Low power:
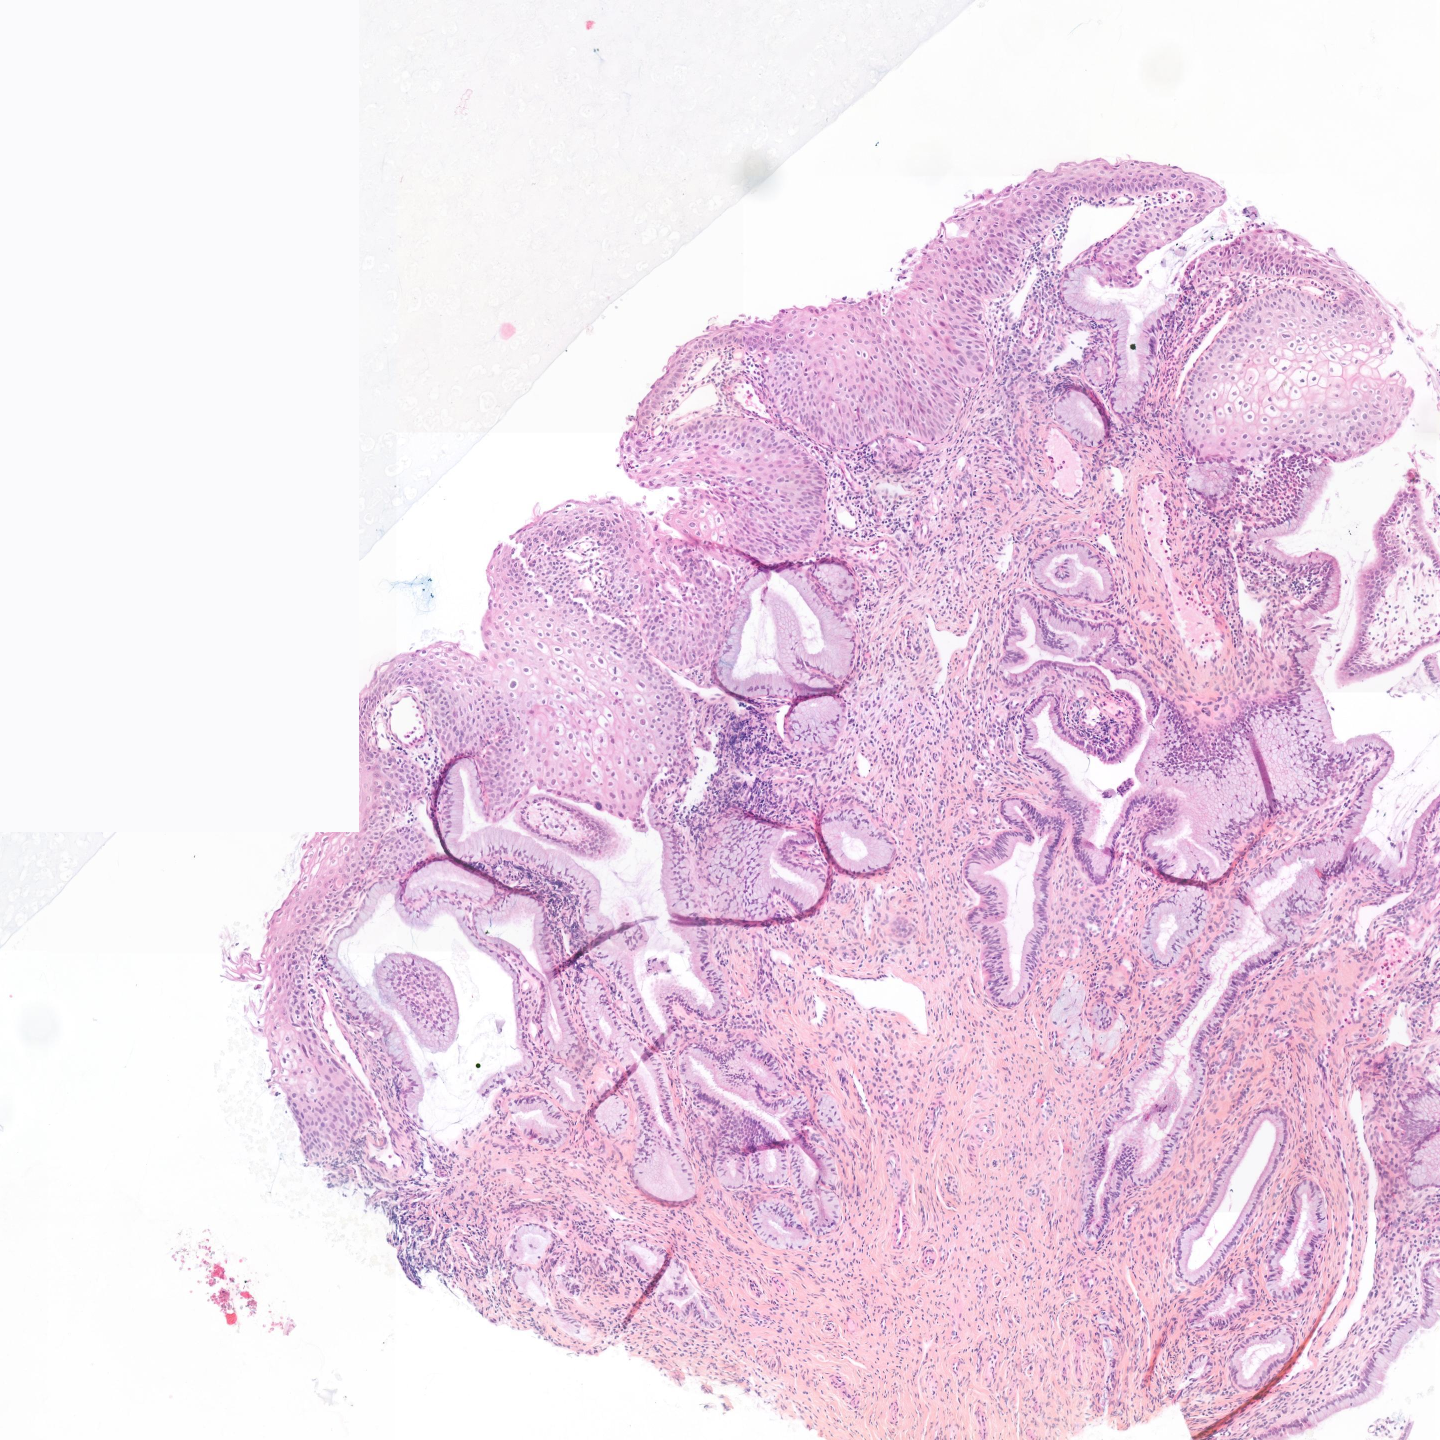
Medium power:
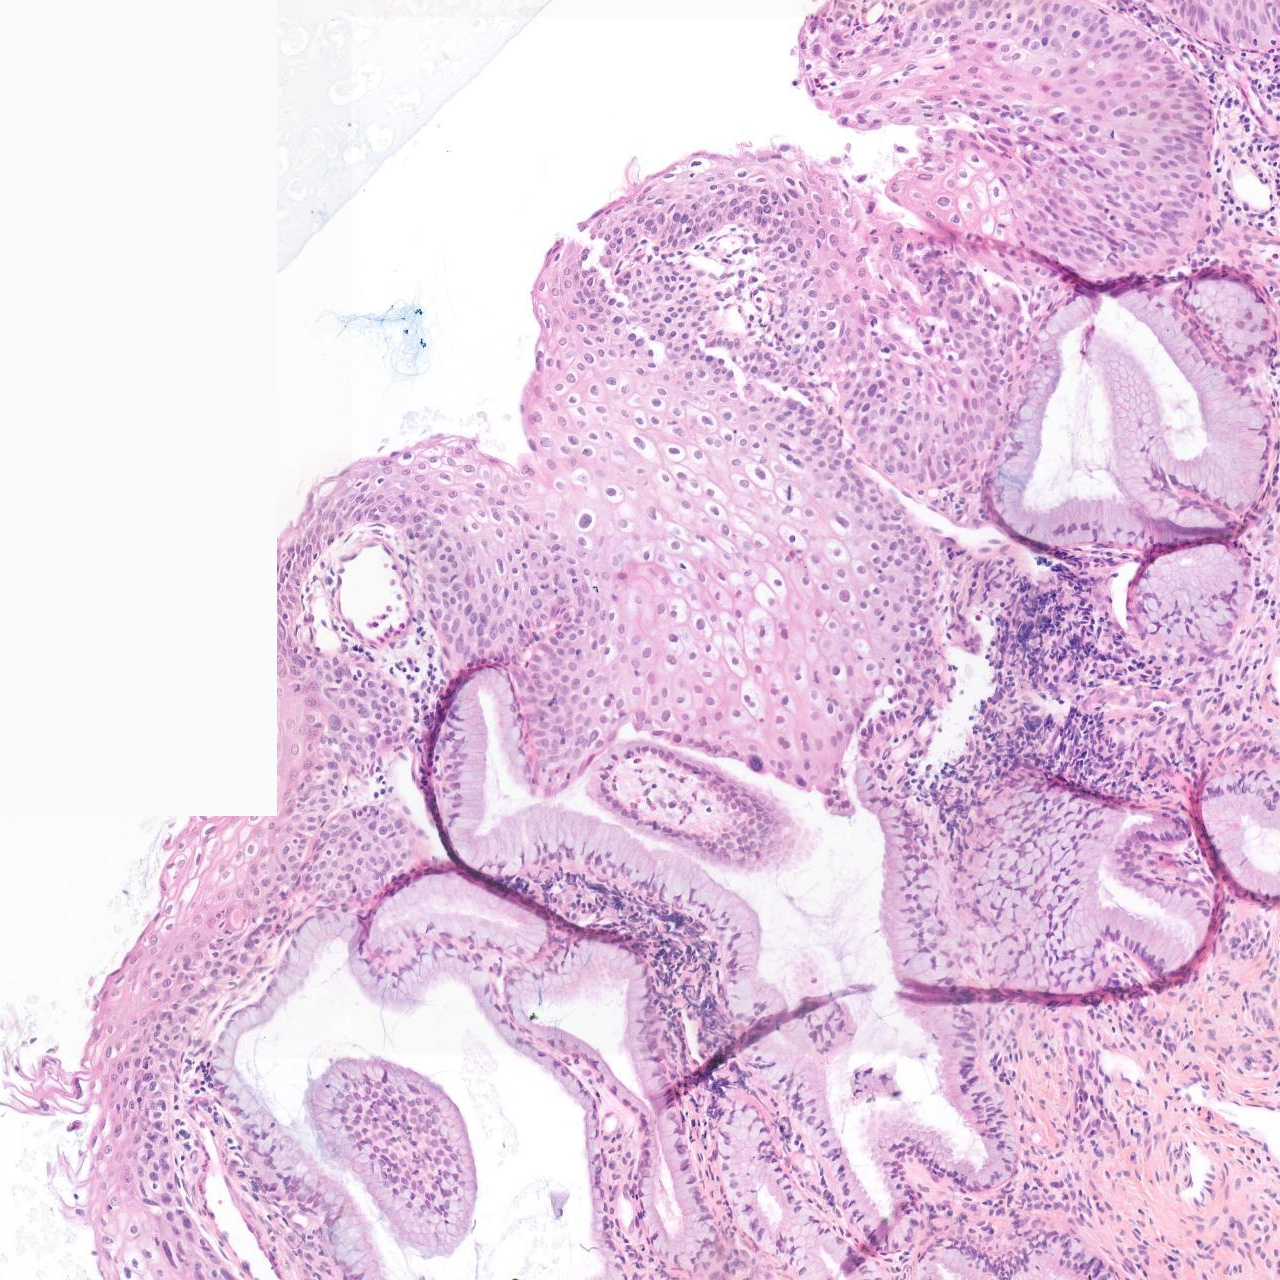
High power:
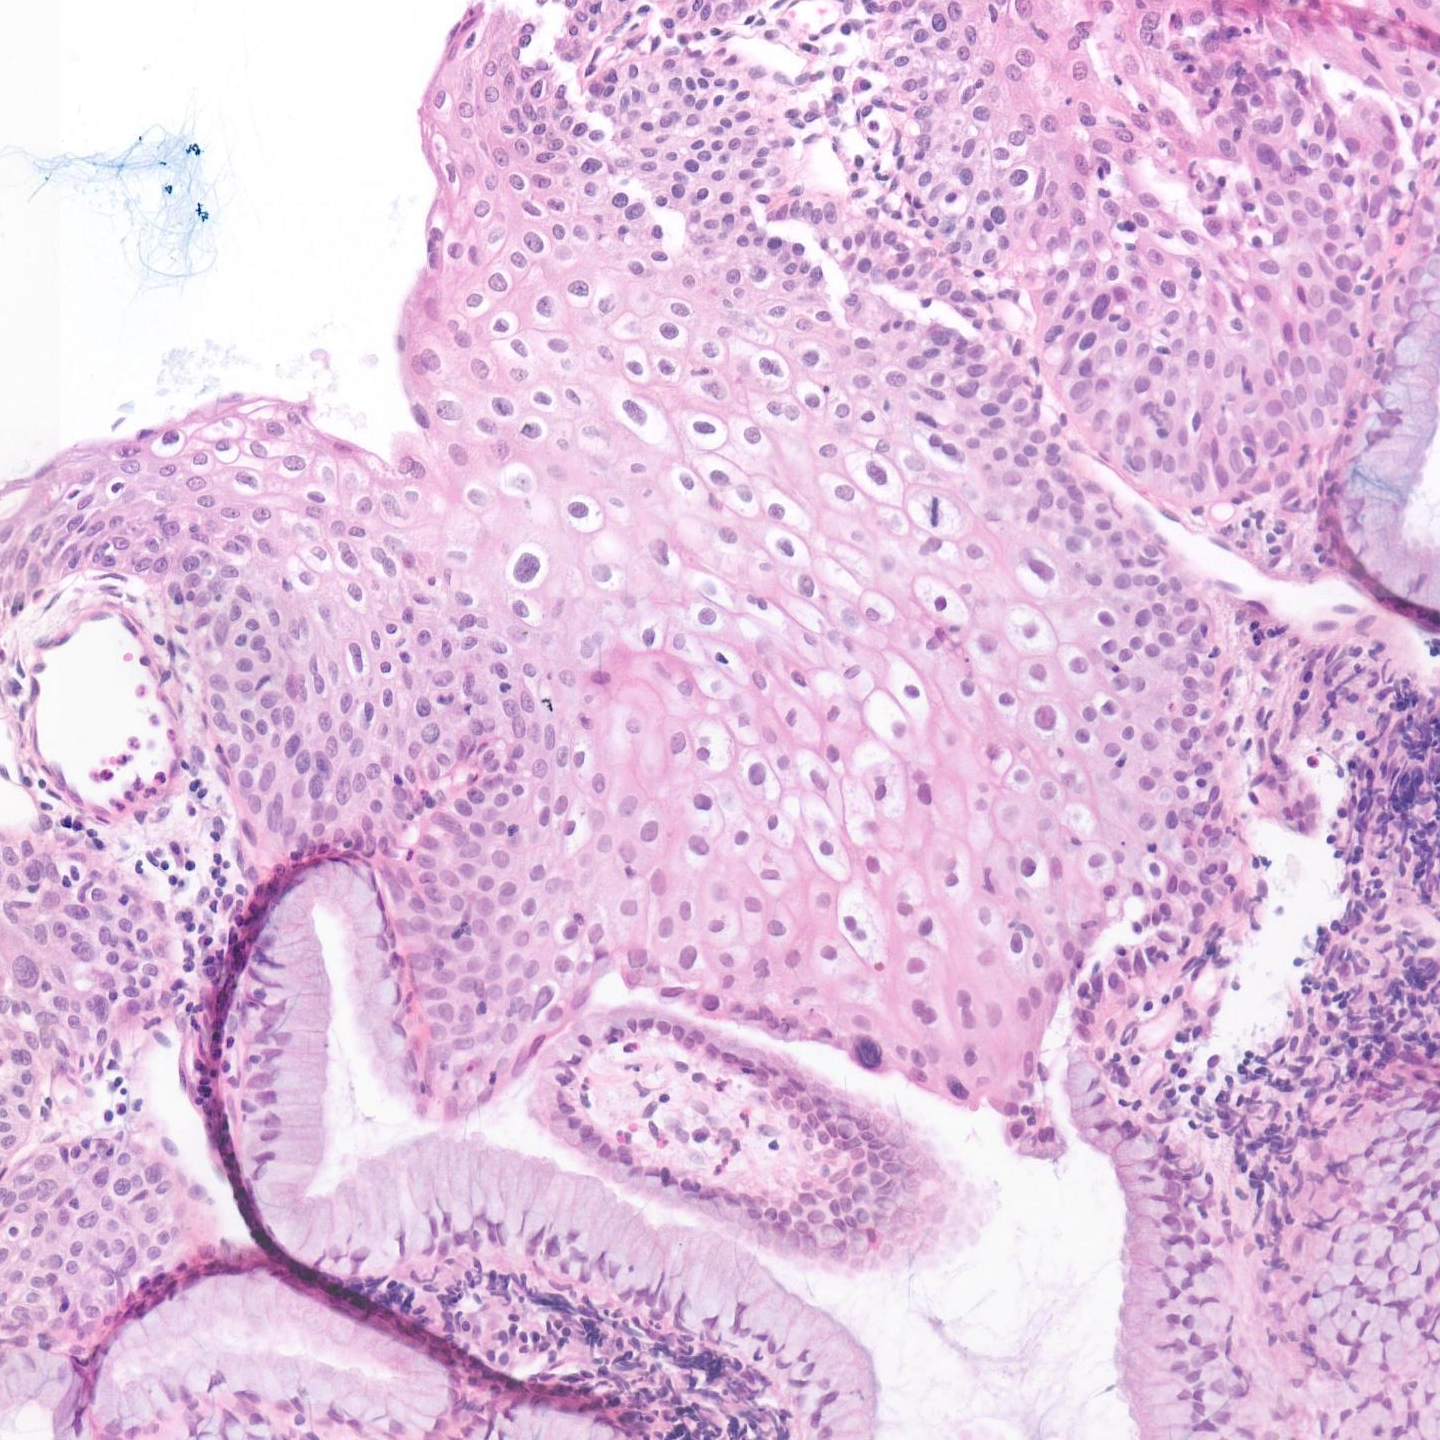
Biopsy of the uterine cervix.
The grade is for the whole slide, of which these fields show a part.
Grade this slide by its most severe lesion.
Most severe finding on the slide: LSIL (low-grade squamous intraepithelial lesion).